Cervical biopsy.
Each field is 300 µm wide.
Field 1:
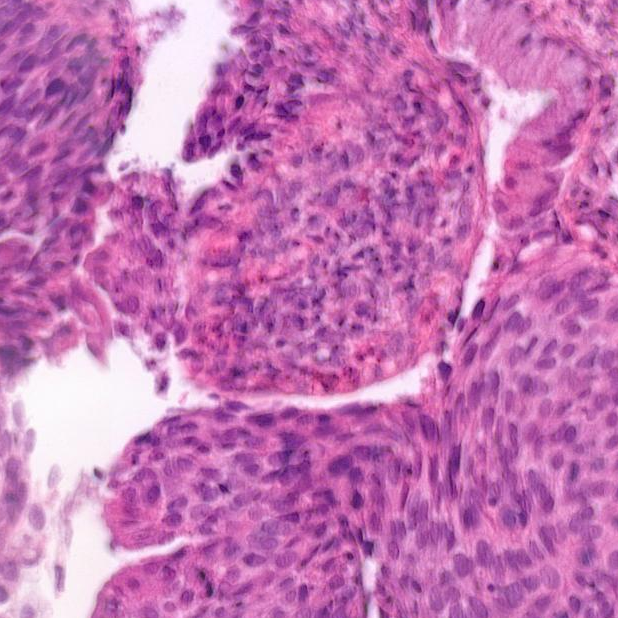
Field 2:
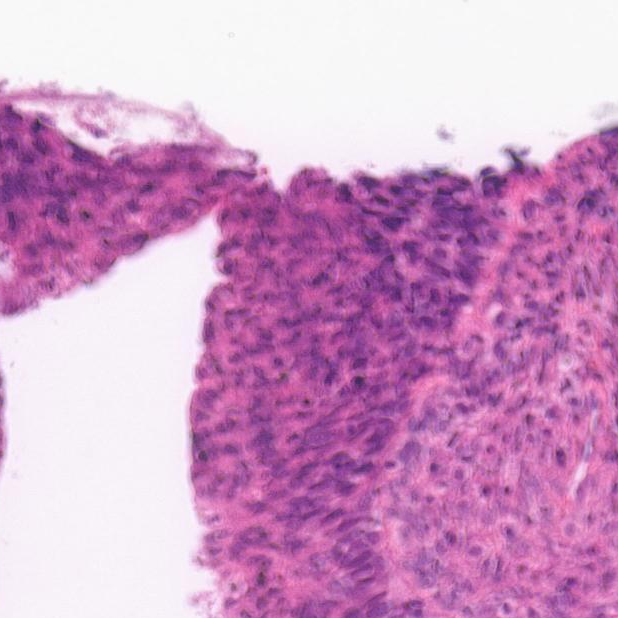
Field 1: HSIL (high-grade squamous intraepithelial lesion).
Field 2: HSIL (high-grade squamous intraepithelial lesion).